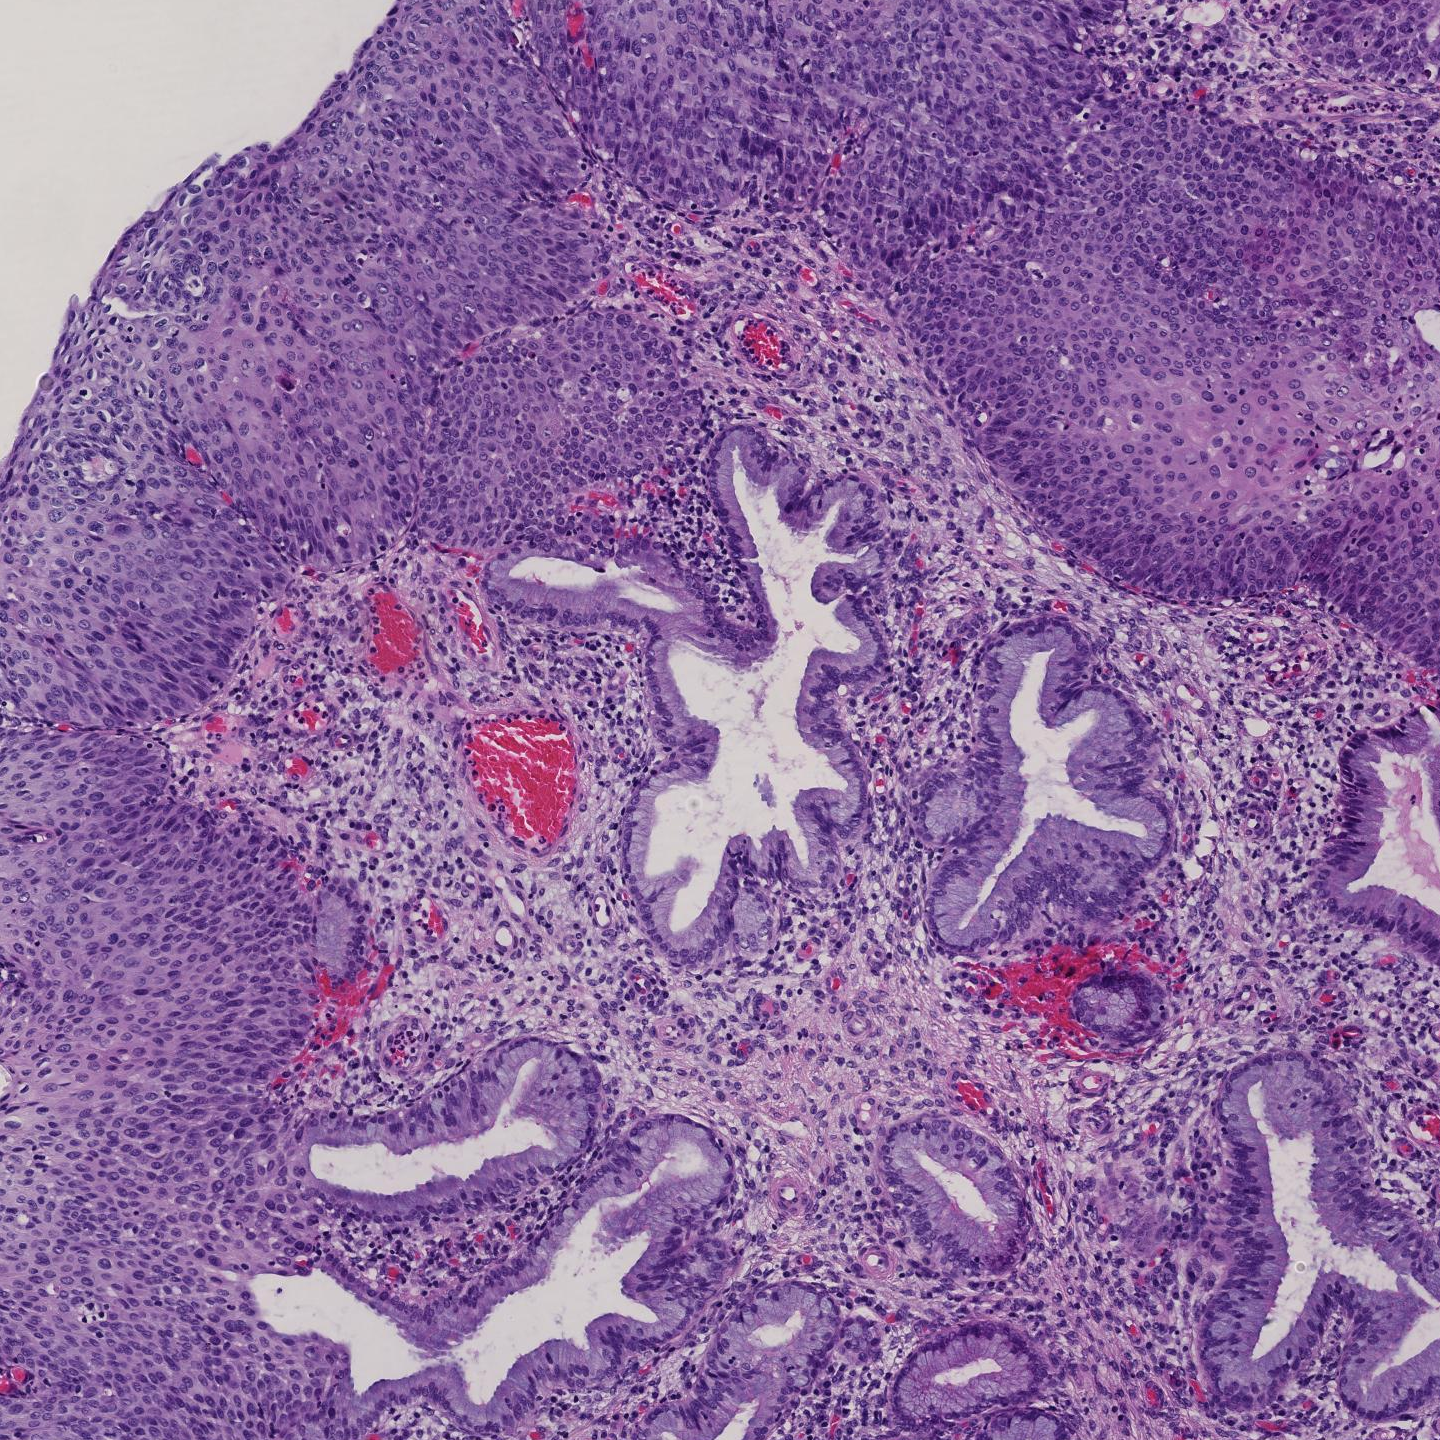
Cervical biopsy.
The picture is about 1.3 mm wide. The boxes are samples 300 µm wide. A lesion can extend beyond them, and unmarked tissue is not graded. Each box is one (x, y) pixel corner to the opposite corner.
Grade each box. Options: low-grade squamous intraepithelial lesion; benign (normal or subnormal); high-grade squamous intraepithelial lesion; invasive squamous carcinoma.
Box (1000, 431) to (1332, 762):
High-grade squamous intraepithelial lesion.
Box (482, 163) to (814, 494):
High-grade squamous intraepithelial lesion.
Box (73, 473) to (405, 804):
High-grade squamous intraepithelial lesion.
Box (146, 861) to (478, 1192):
High-grade squamous intraepithelial lesion.